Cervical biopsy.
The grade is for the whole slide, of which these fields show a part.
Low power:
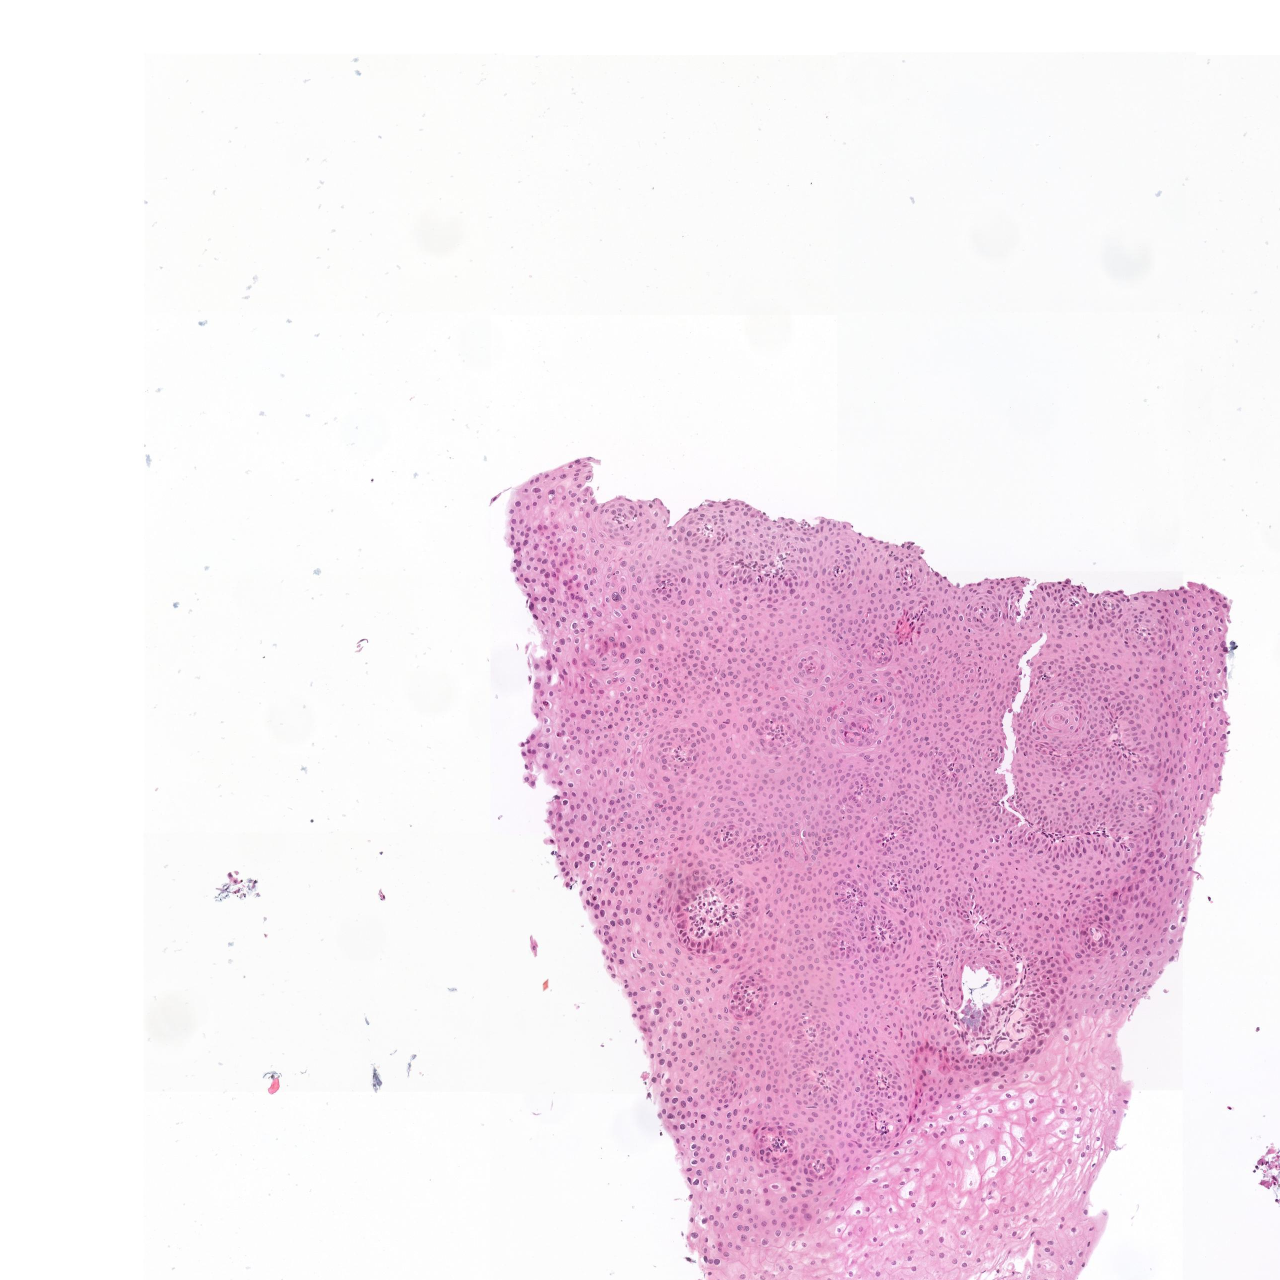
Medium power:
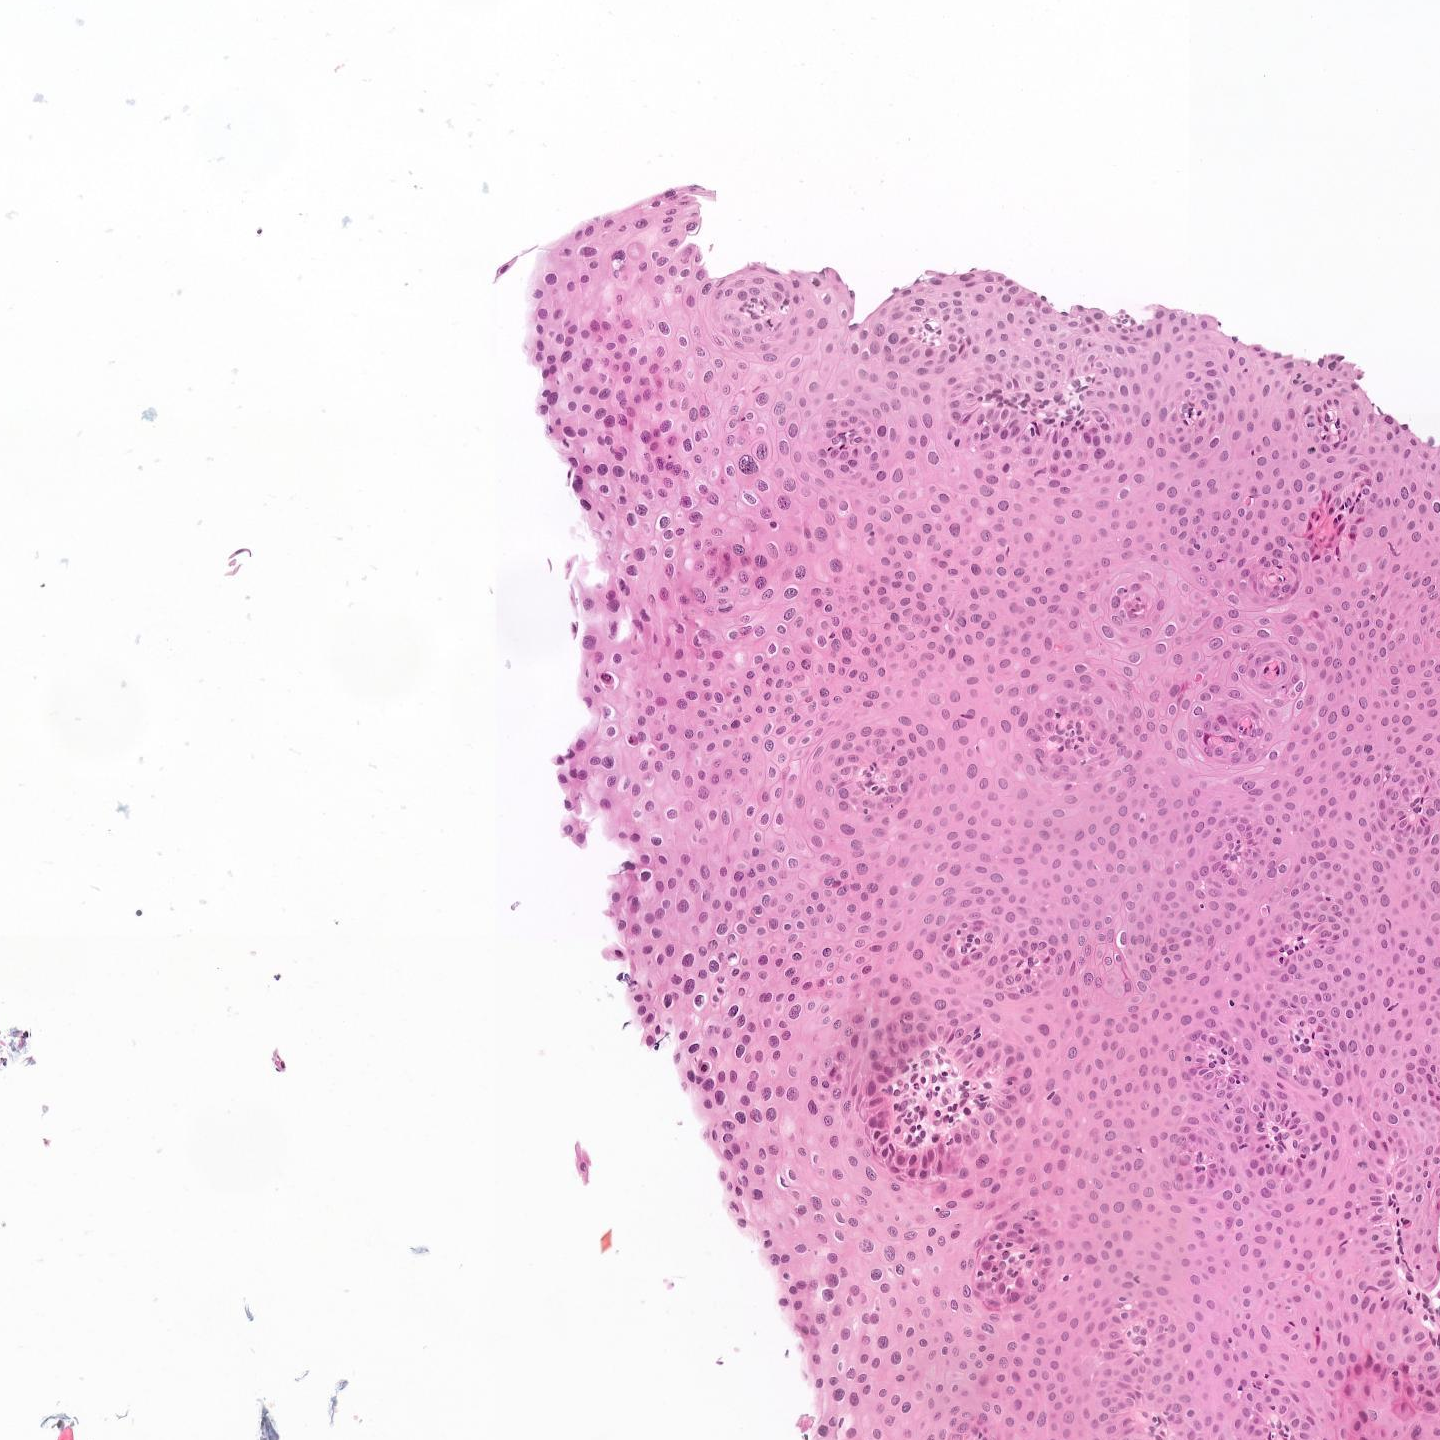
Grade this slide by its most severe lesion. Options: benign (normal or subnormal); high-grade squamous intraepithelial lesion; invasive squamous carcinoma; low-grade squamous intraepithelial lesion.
Low-grade squamous intraepithelial lesion.